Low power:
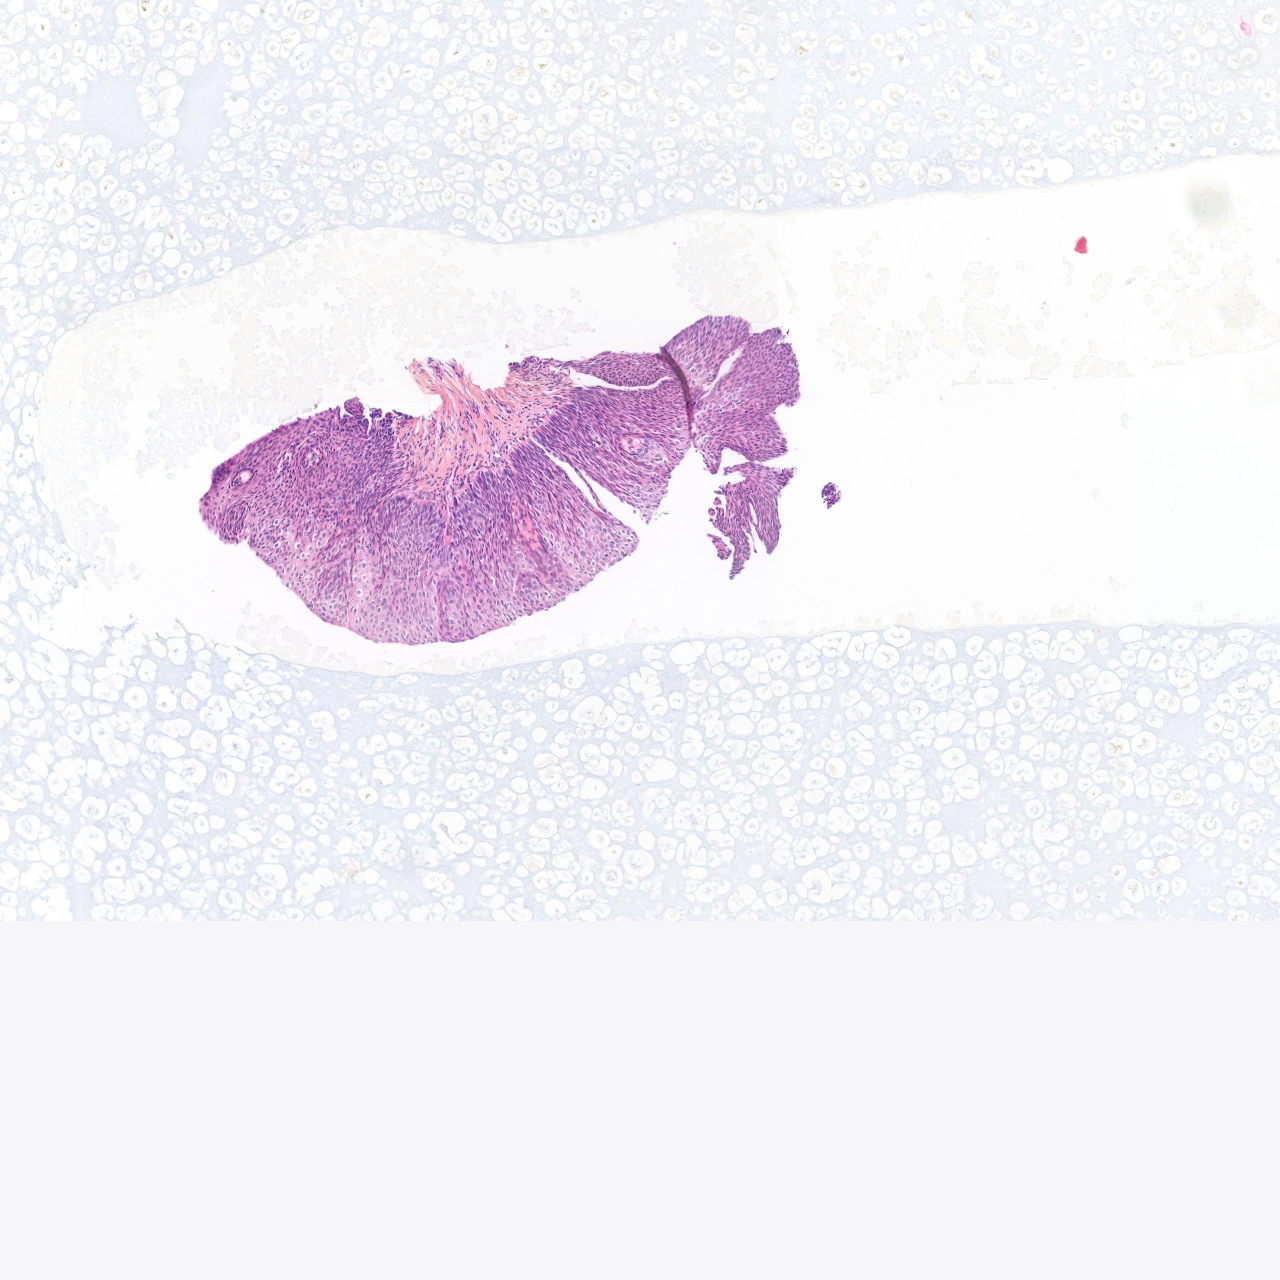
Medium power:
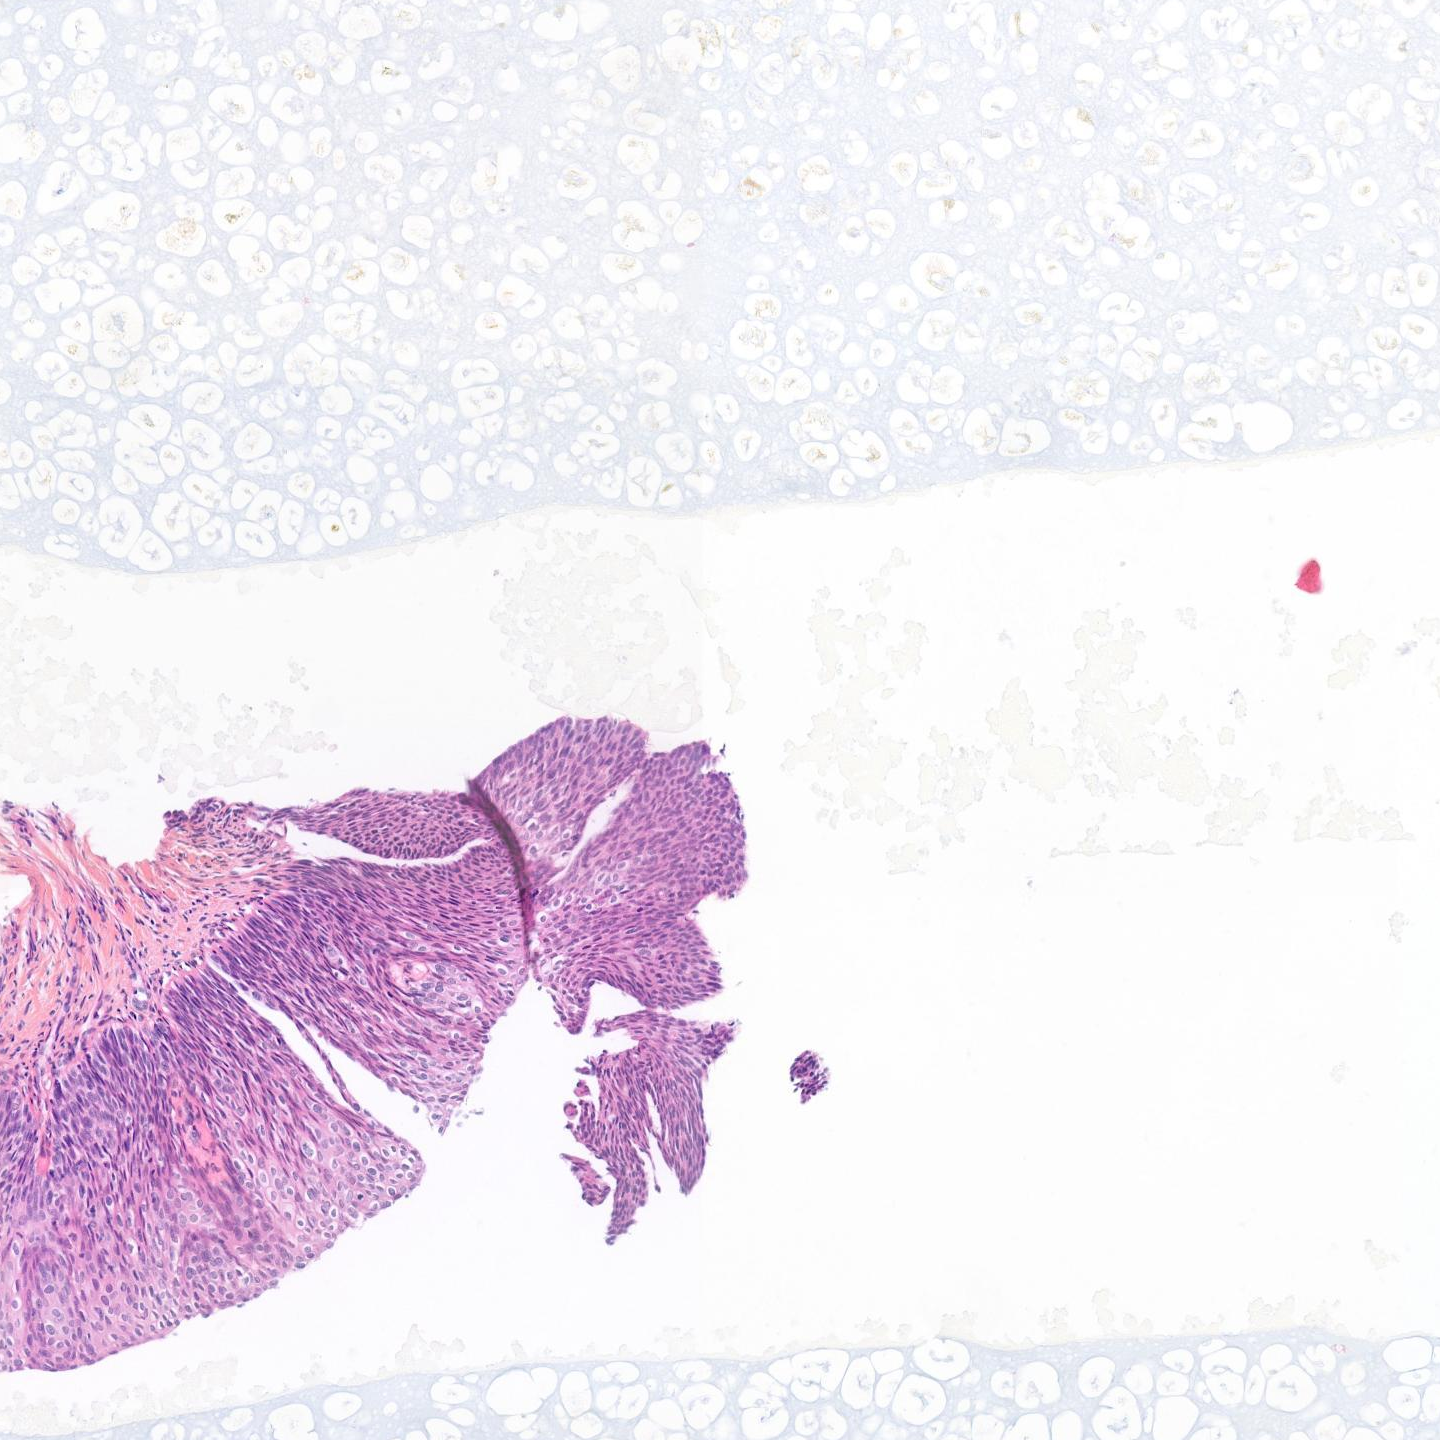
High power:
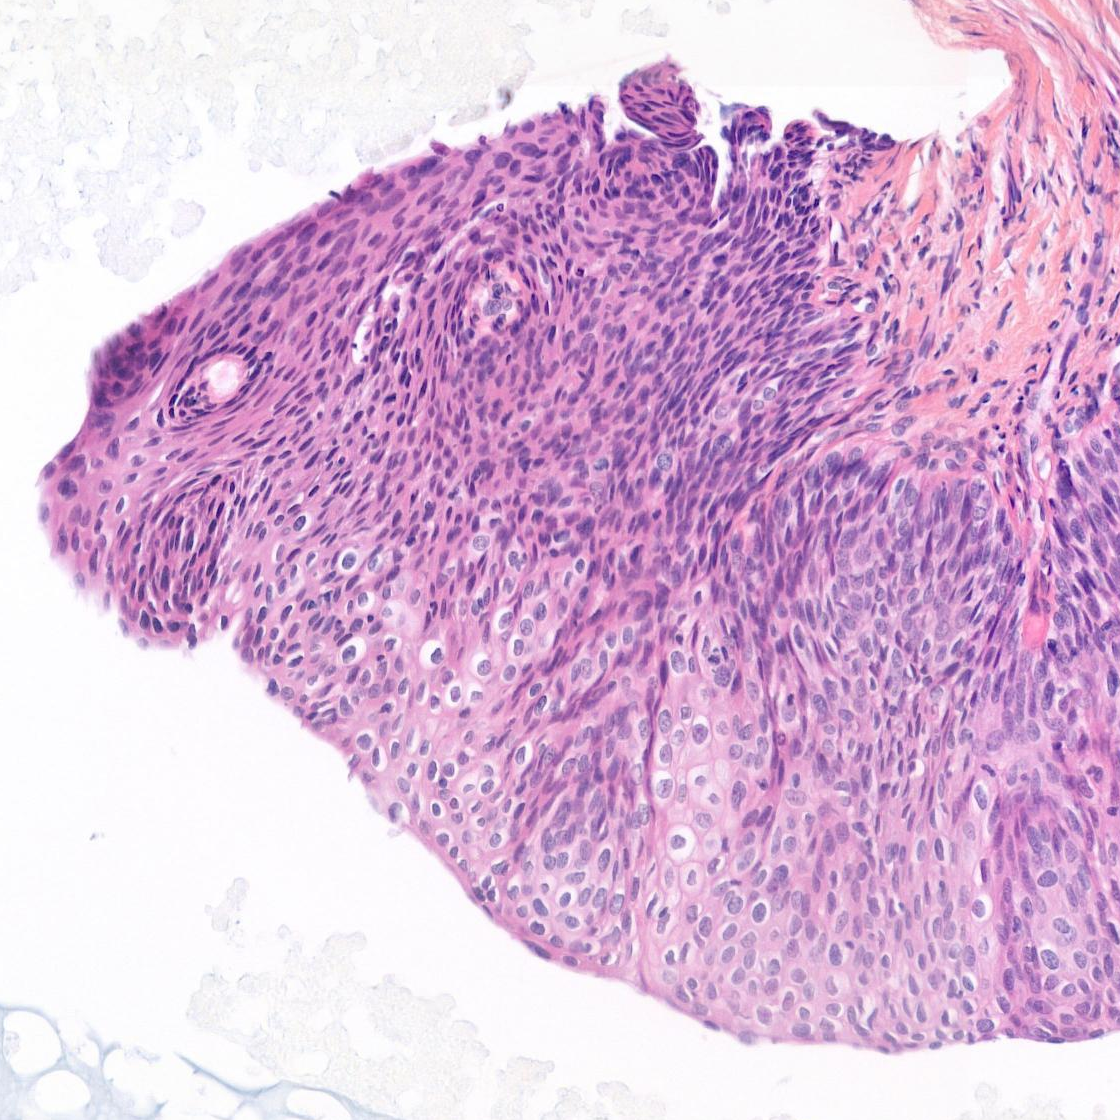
Cervical biopsy.
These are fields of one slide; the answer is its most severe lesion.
Slide grade: HSIL (high-grade squamous intraepithelial lesion).